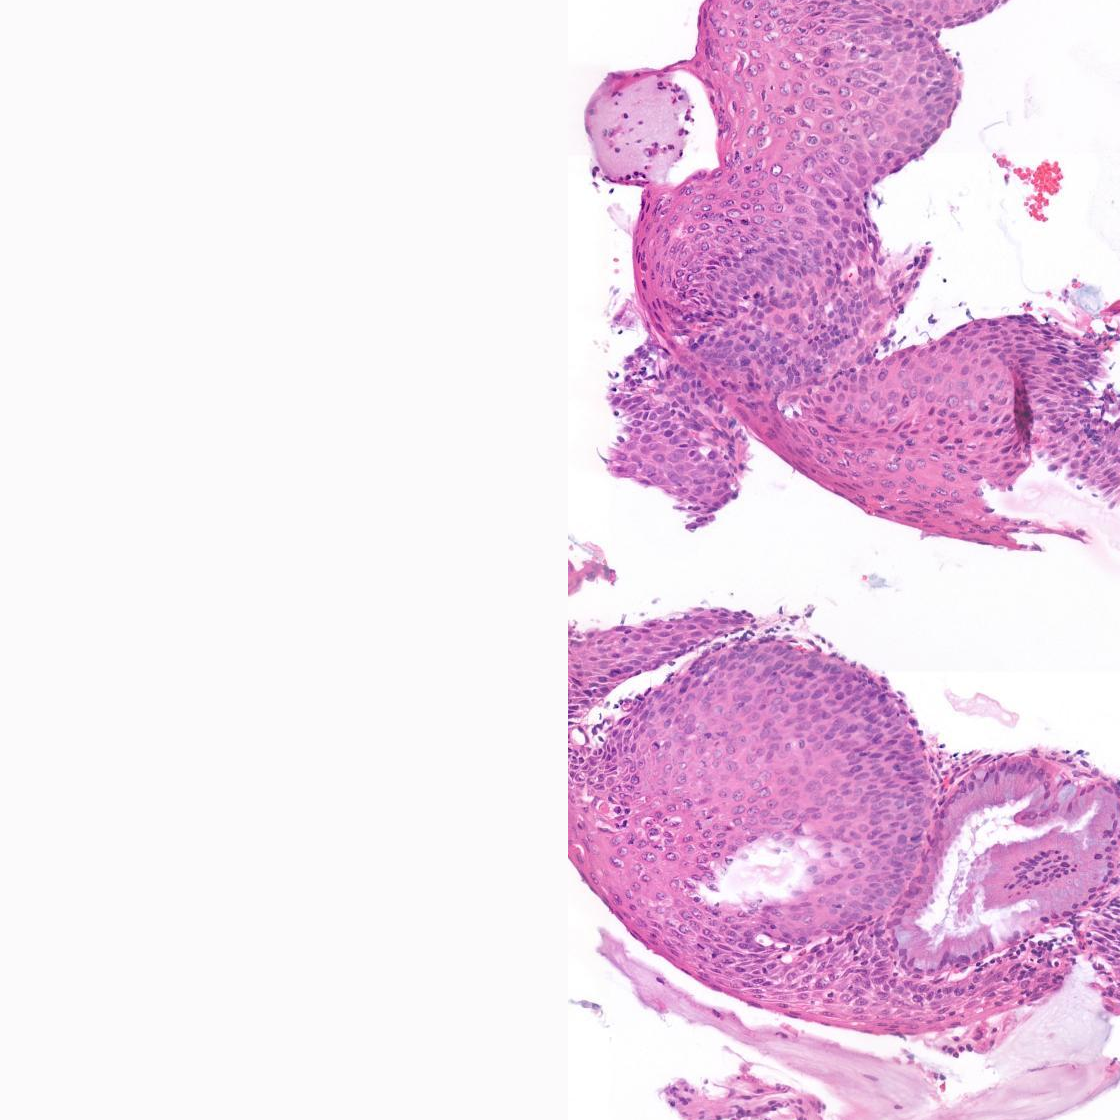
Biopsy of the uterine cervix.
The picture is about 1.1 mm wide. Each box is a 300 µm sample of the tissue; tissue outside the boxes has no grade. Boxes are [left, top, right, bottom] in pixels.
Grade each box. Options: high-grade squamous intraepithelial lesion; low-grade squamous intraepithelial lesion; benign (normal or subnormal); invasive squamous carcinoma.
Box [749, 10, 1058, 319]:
High-grade squamous intraepithelial lesion.
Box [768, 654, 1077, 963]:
High-grade squamous intraepithelial lesion.